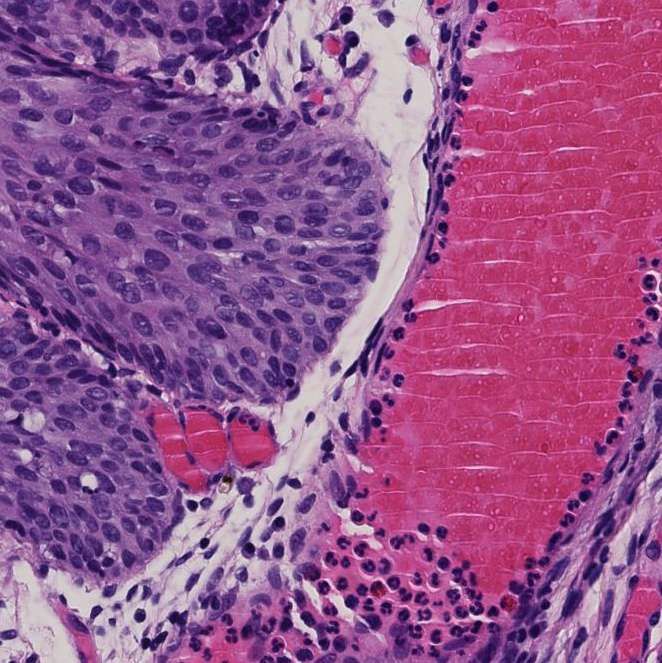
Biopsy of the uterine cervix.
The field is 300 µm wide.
HSIL (high-grade squamous intraepithelial lesion).